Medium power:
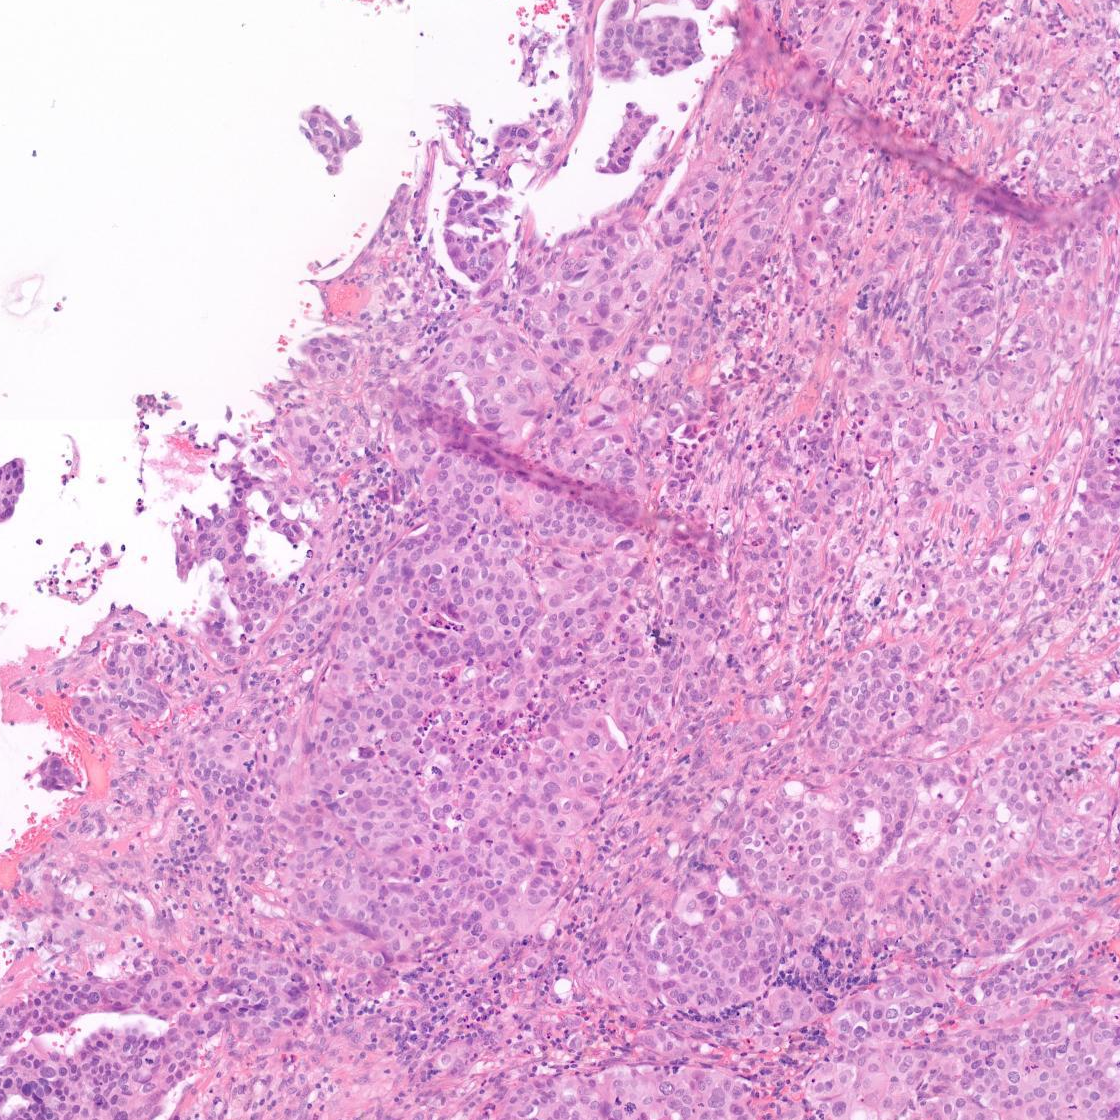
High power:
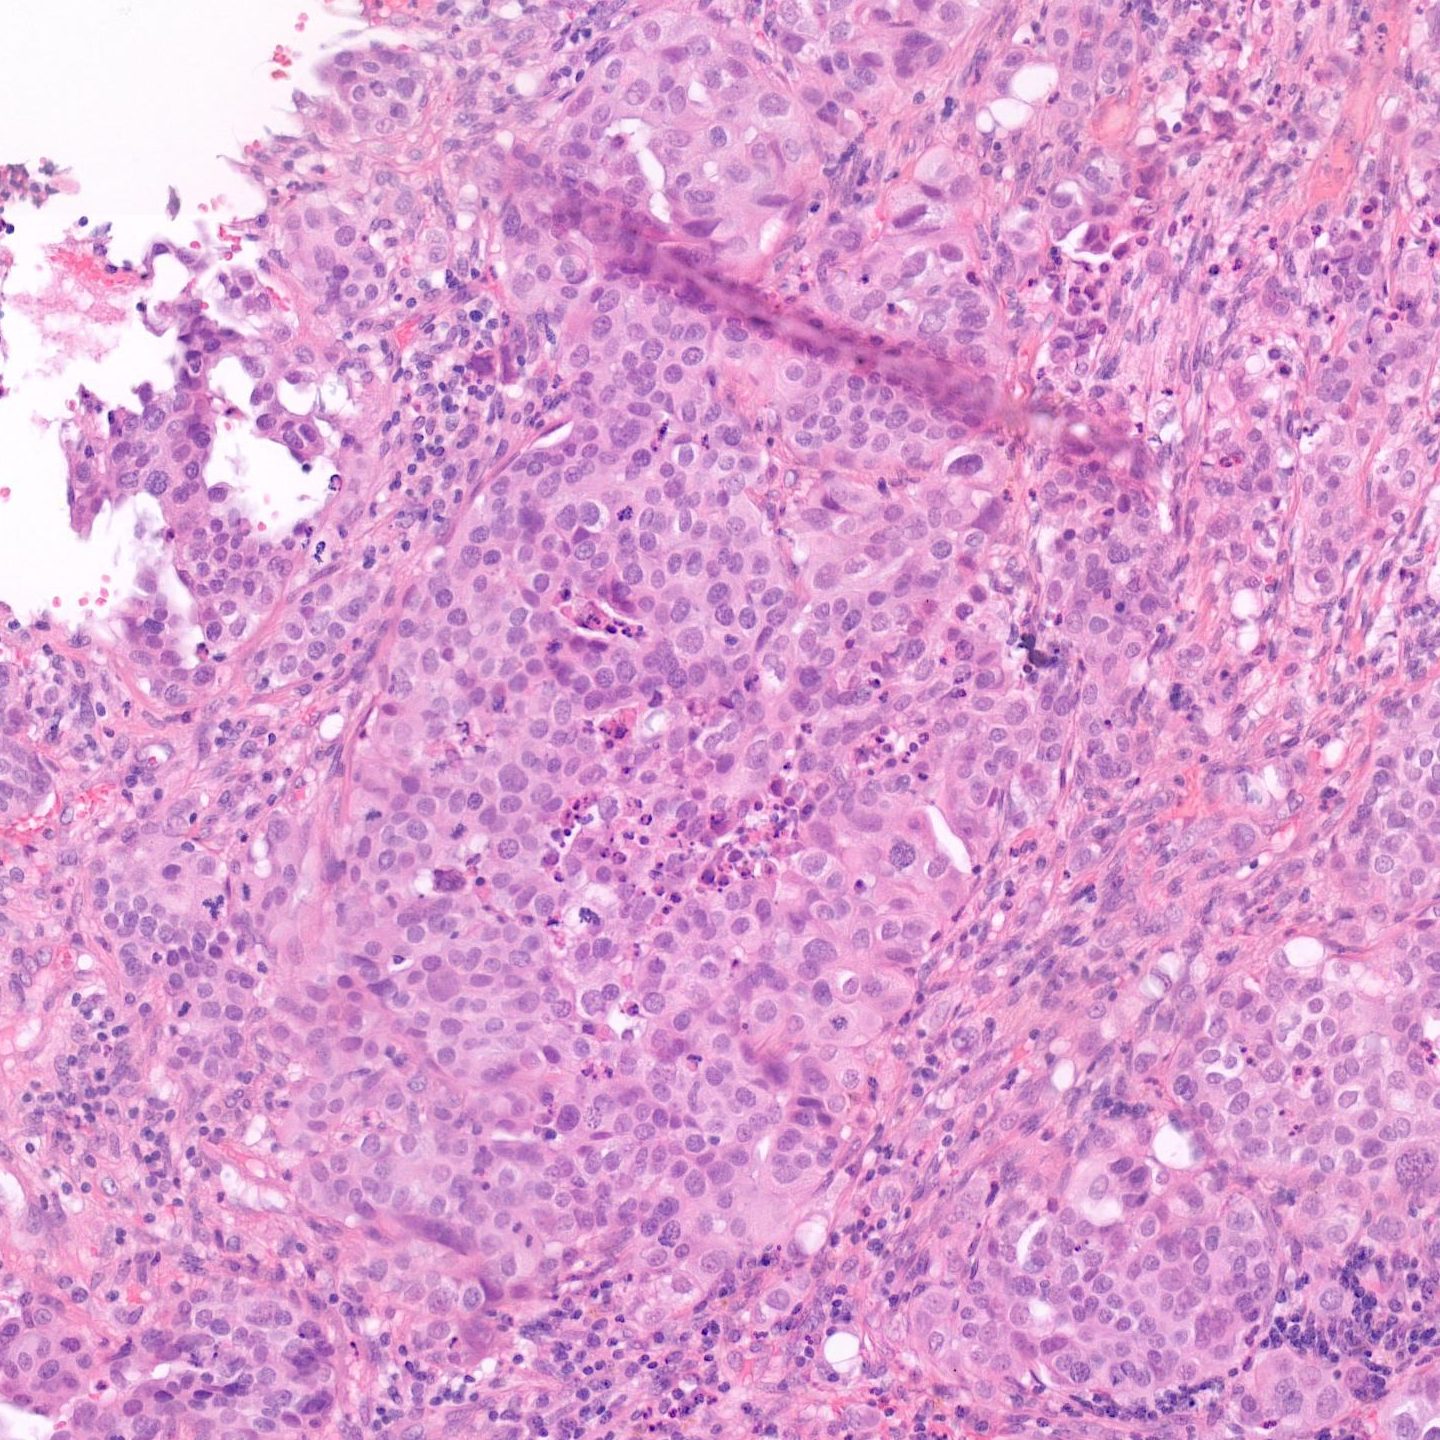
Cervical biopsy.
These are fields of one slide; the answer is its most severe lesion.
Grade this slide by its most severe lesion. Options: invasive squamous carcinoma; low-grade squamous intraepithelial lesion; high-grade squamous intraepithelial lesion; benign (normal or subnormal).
Invasive squamous carcinoma.